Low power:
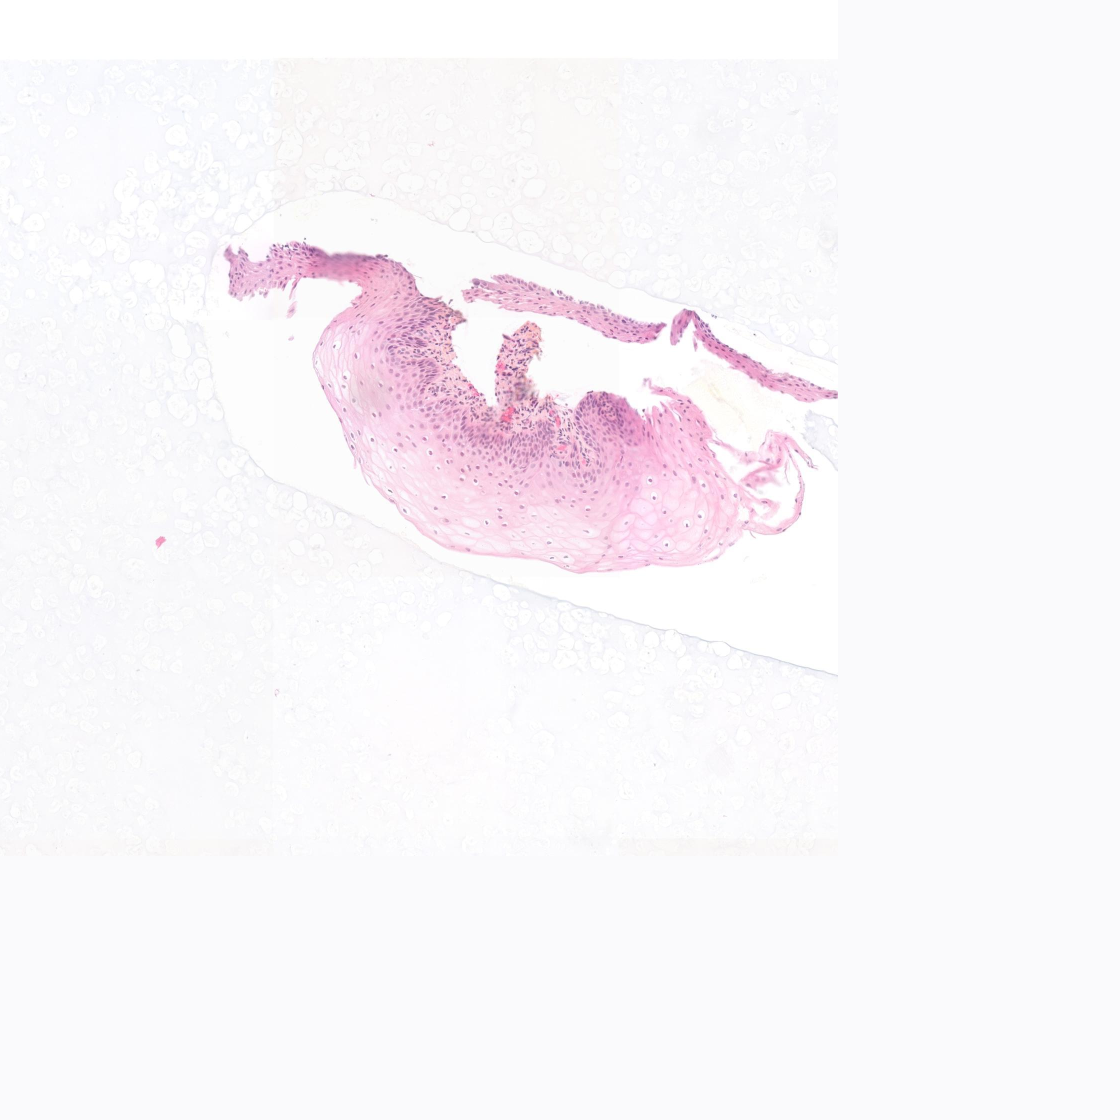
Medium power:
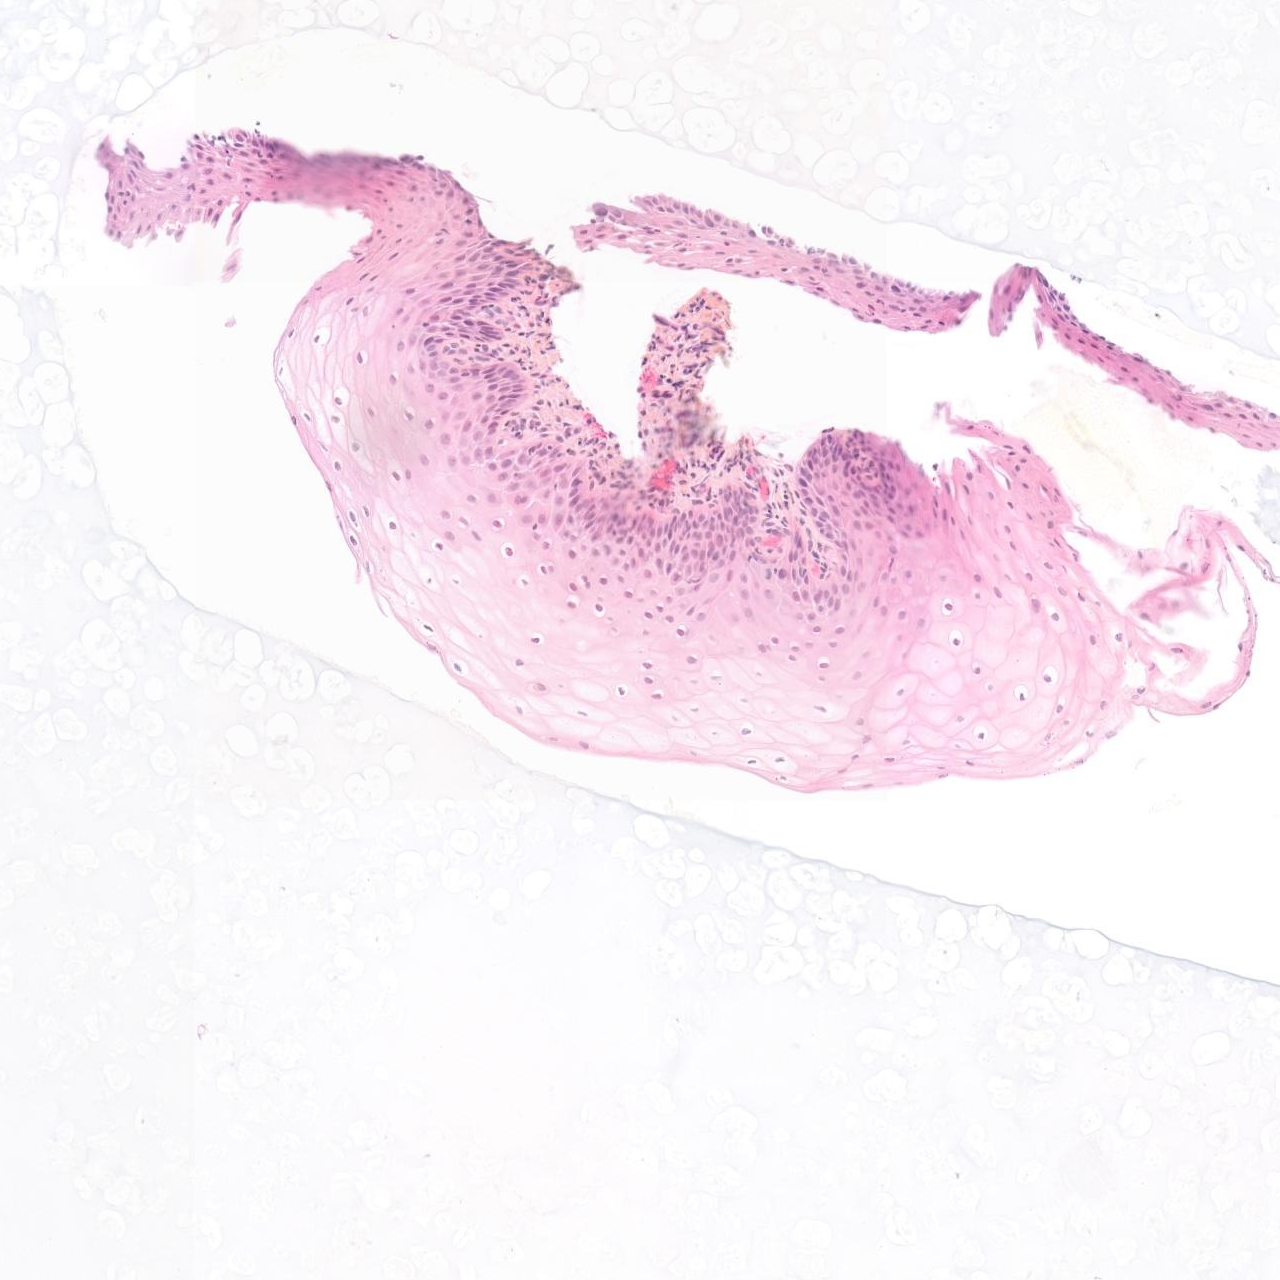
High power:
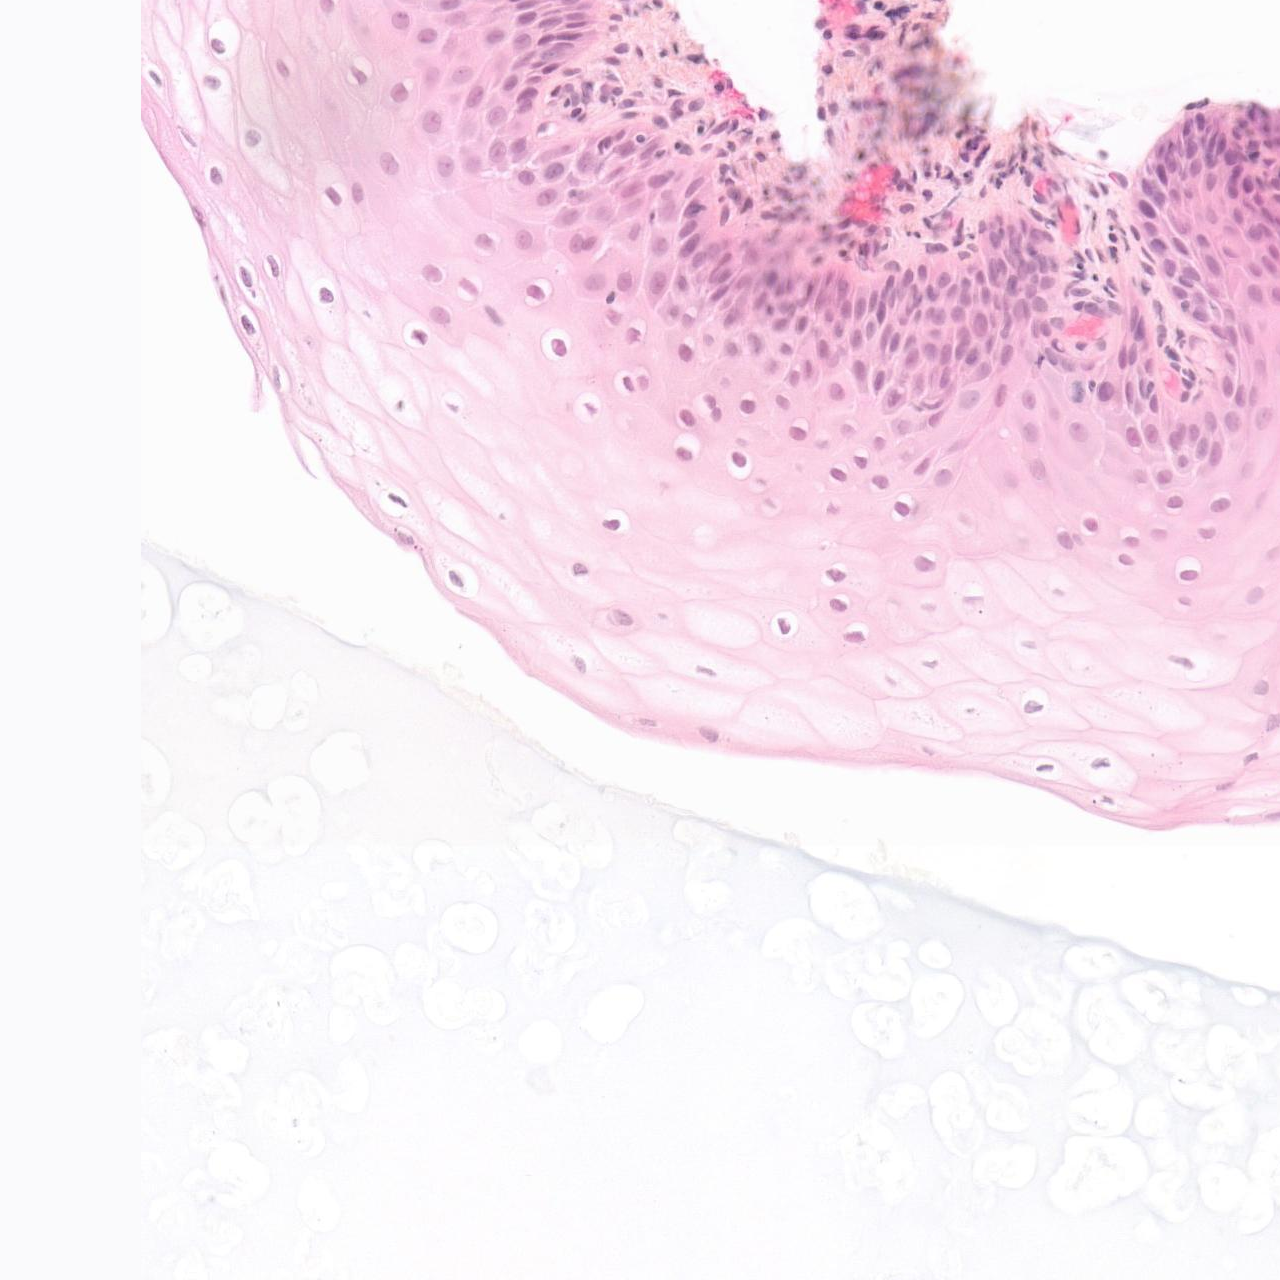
Biopsy of the uterine cervix.
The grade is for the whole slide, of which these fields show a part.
Most severe finding on the slide: benign (normal or subnormal).